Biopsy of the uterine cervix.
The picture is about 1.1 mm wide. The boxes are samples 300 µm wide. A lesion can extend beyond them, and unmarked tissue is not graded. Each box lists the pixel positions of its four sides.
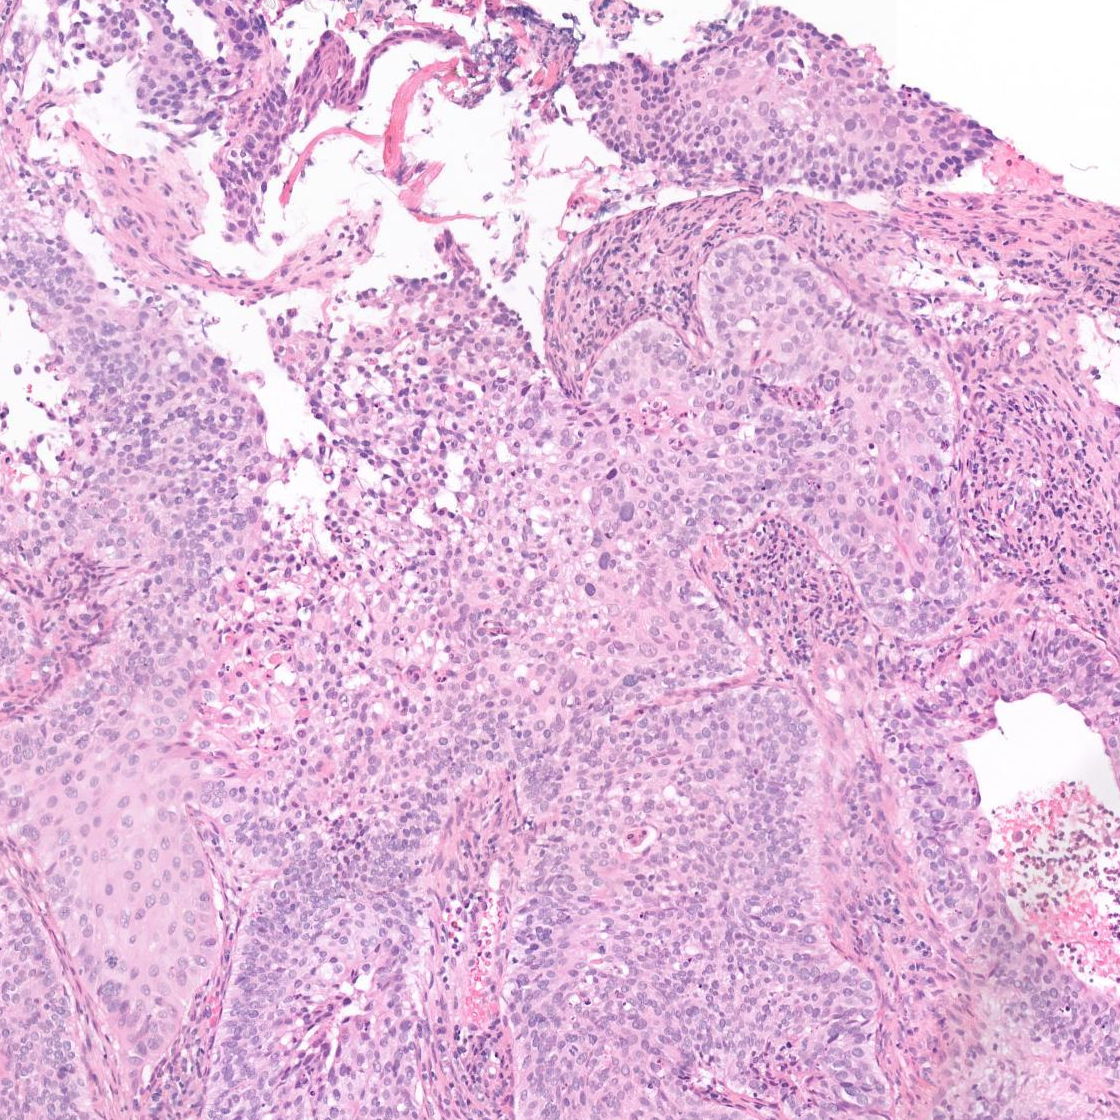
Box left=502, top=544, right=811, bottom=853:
Invasive squamous carcinoma.